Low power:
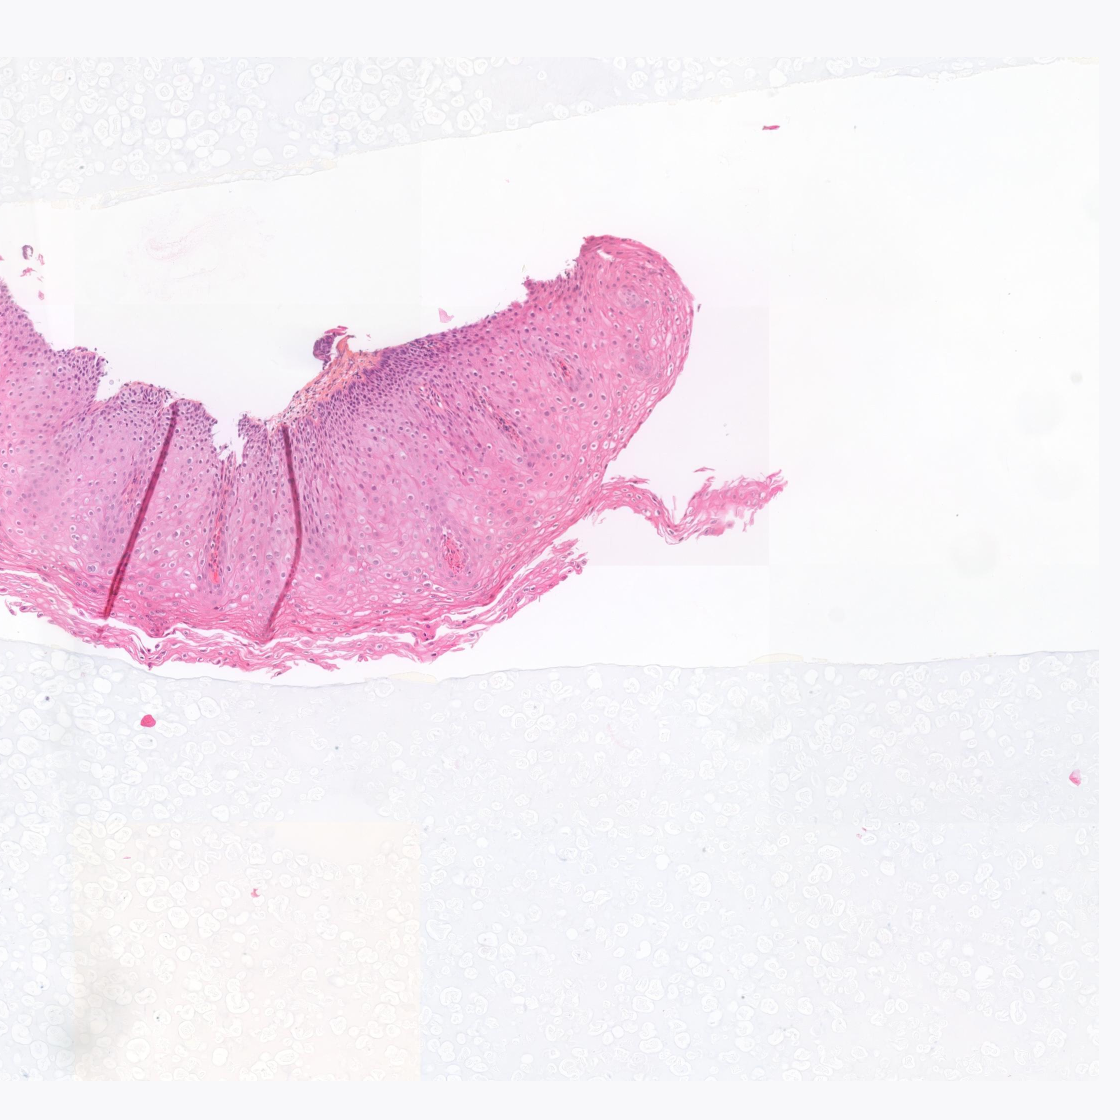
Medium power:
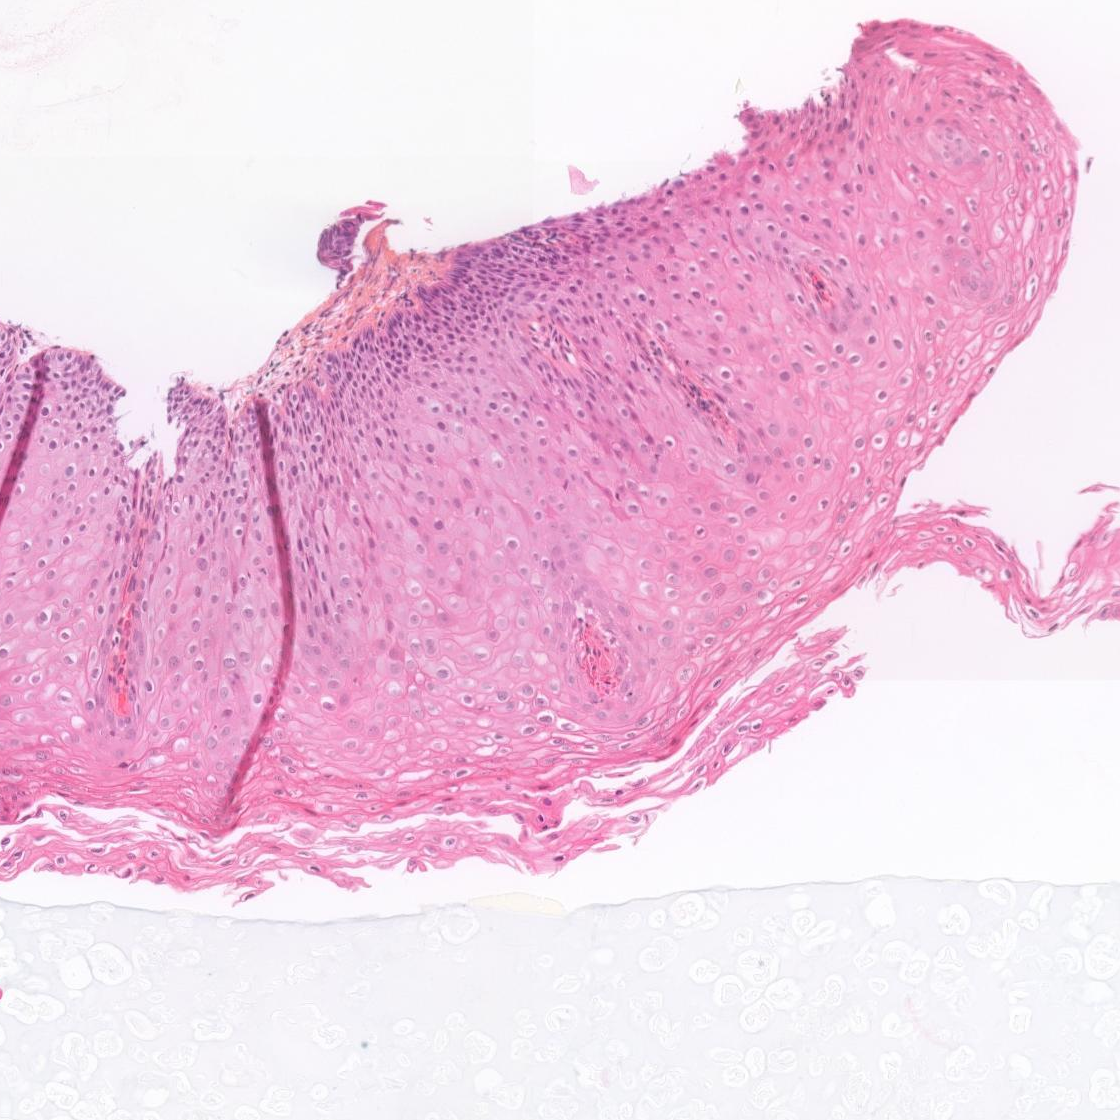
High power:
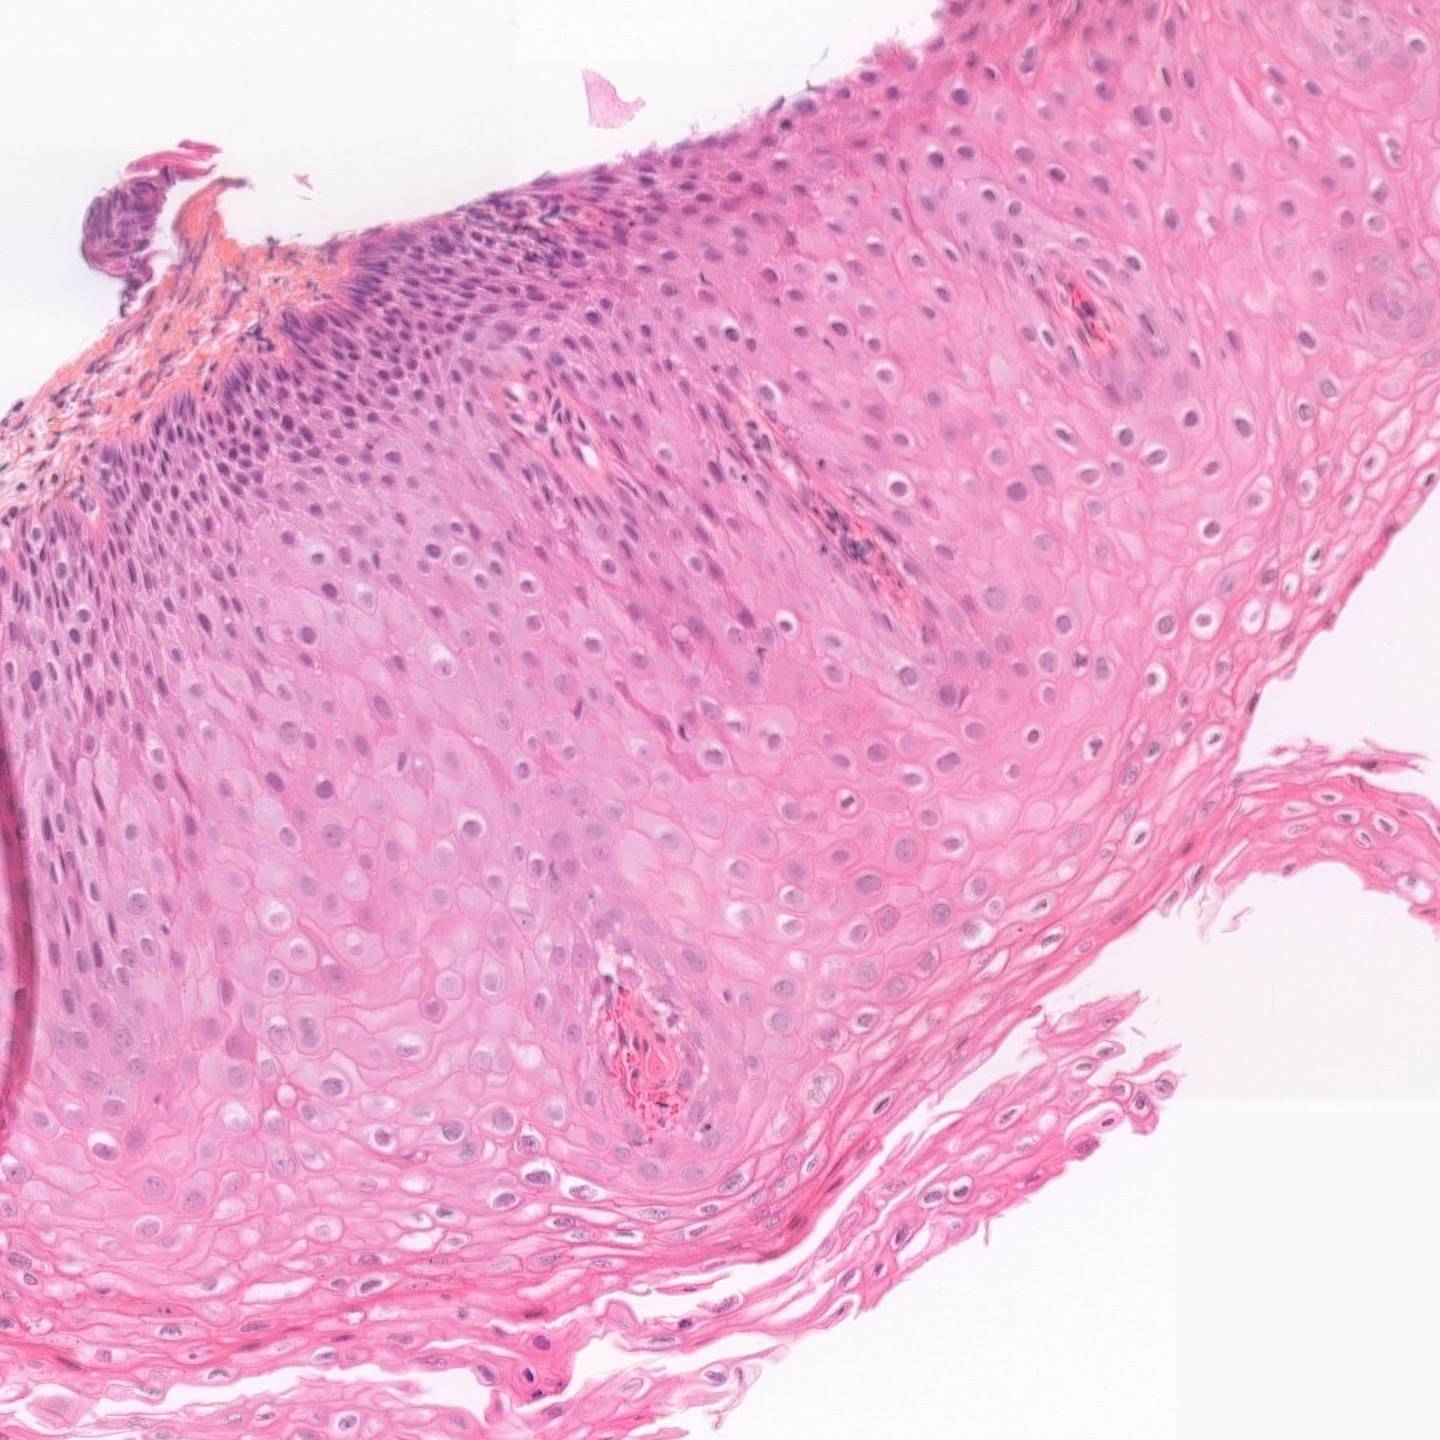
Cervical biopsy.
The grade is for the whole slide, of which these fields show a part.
Slide grade: LSIL (low-grade squamous intraepithelial lesion).